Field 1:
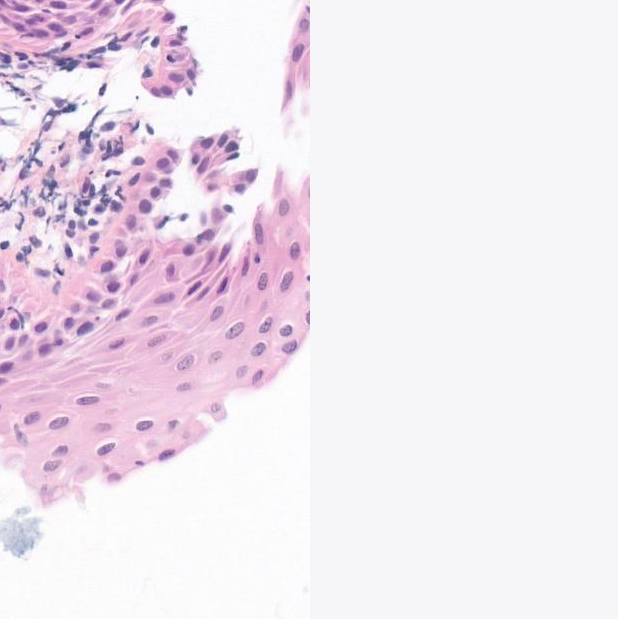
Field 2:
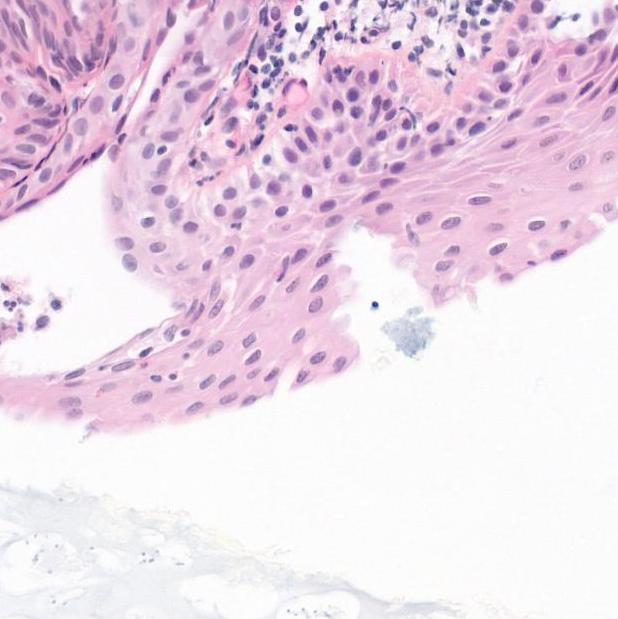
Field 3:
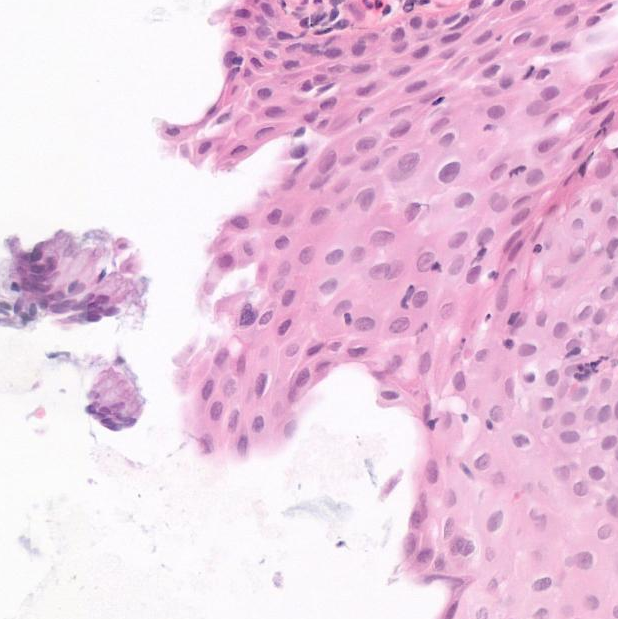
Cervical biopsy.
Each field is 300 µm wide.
Field 1: benign (normal or subnormal).
Field 2: benign (normal or subnormal).
Field 3: low-grade squamous intraepithelial lesion.